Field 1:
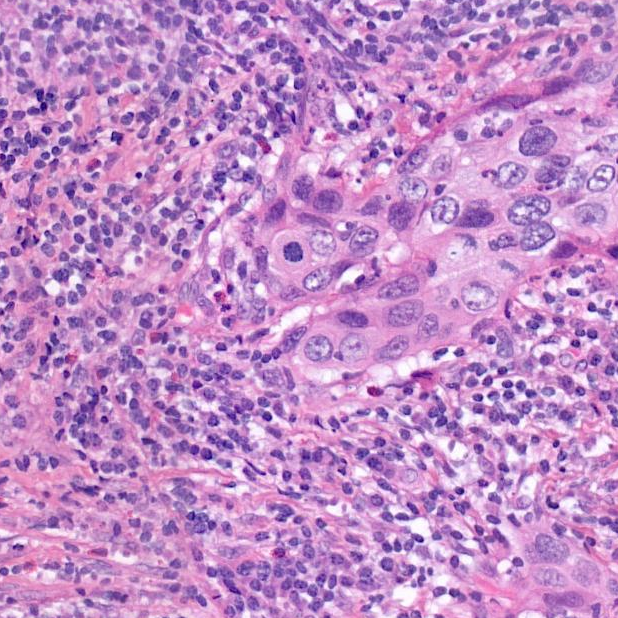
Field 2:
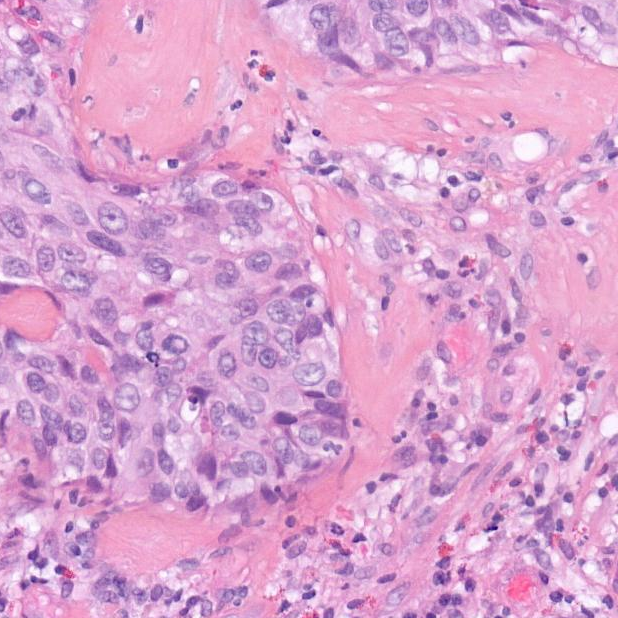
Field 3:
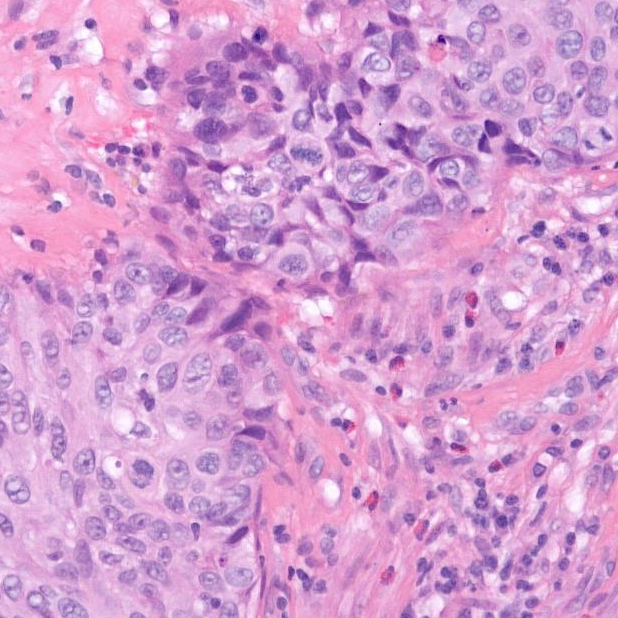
Biopsy of the uterine cervix.
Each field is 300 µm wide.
Field 1: invasive squamous carcinoma.
Field 2: invasive squamous carcinoma.
Field 3: invasive squamous carcinoma.